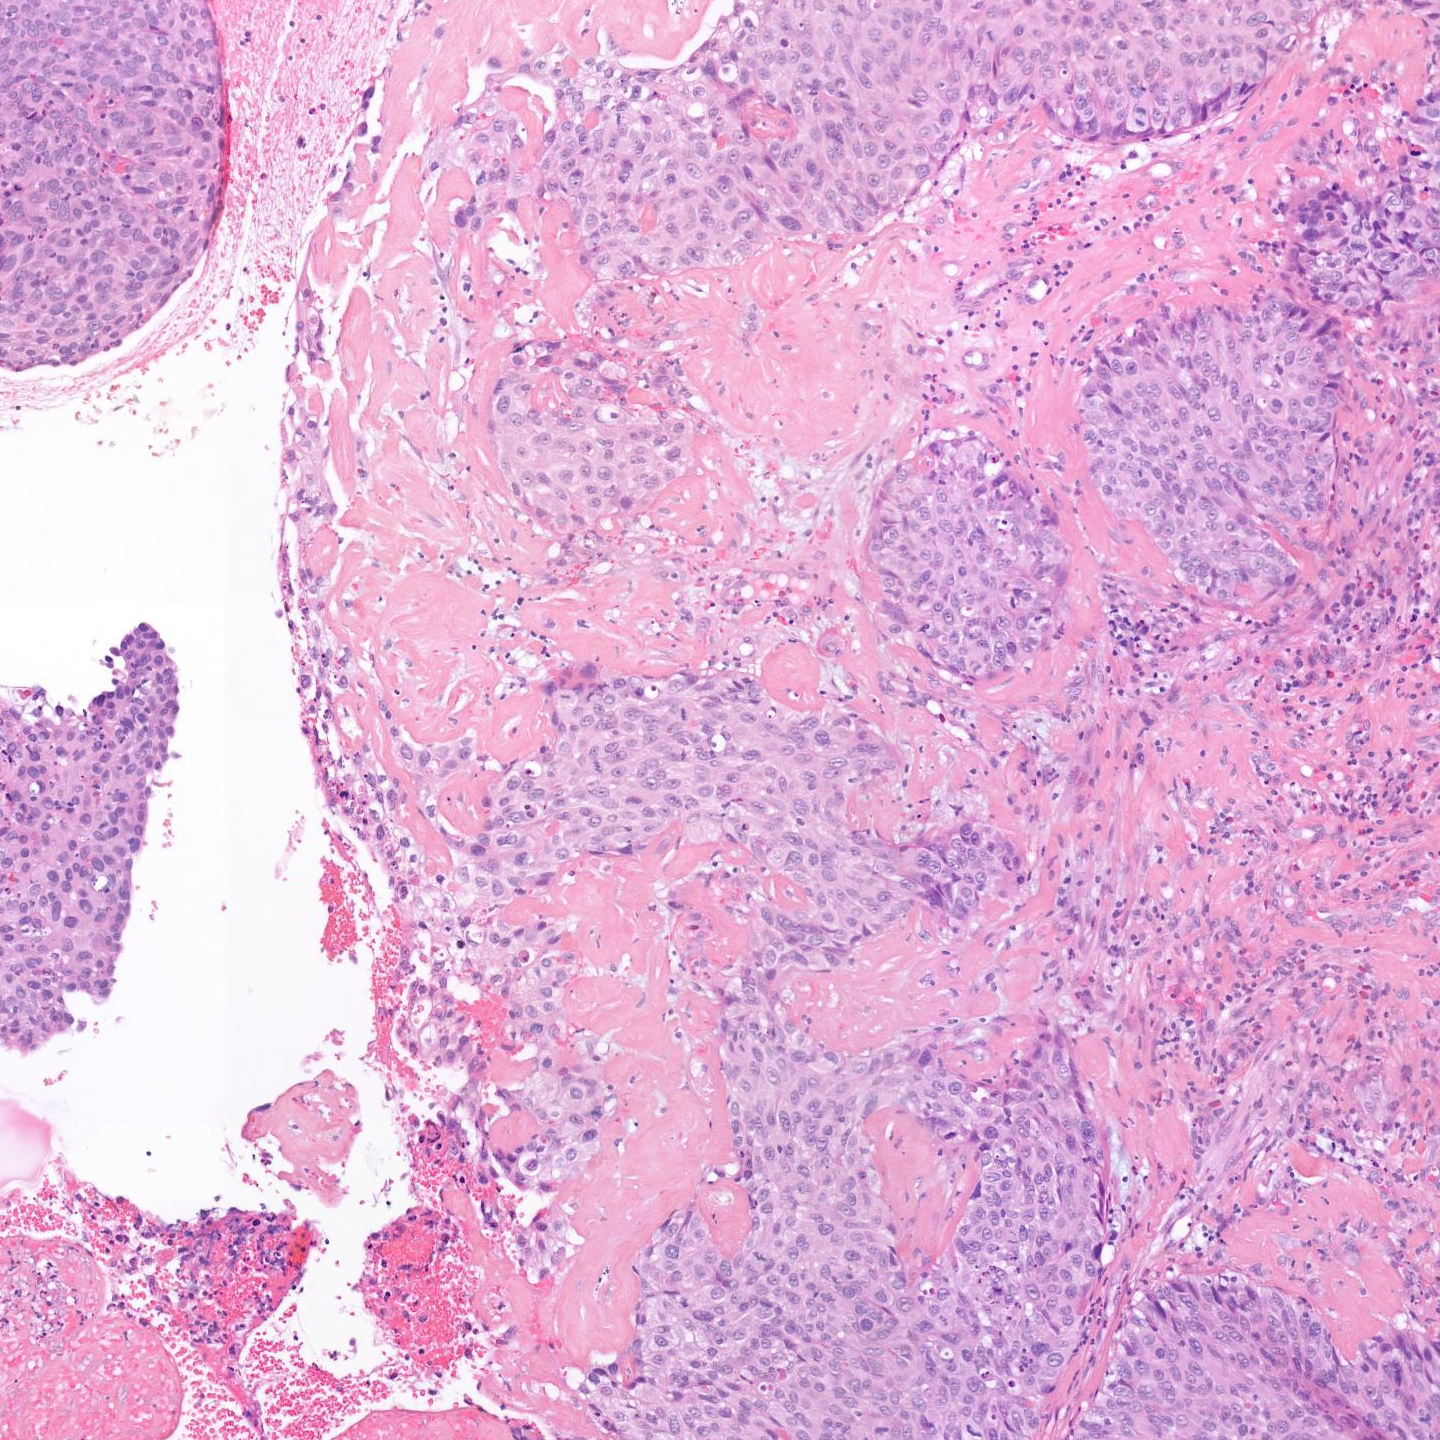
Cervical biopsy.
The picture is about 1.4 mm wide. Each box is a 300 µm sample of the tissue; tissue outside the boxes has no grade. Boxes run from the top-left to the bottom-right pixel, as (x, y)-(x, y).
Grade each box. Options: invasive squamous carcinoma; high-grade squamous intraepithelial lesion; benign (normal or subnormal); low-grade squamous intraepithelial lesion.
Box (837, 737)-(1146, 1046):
Invasive squamous carcinoma.
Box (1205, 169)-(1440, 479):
Invasive squamous carcinoma.